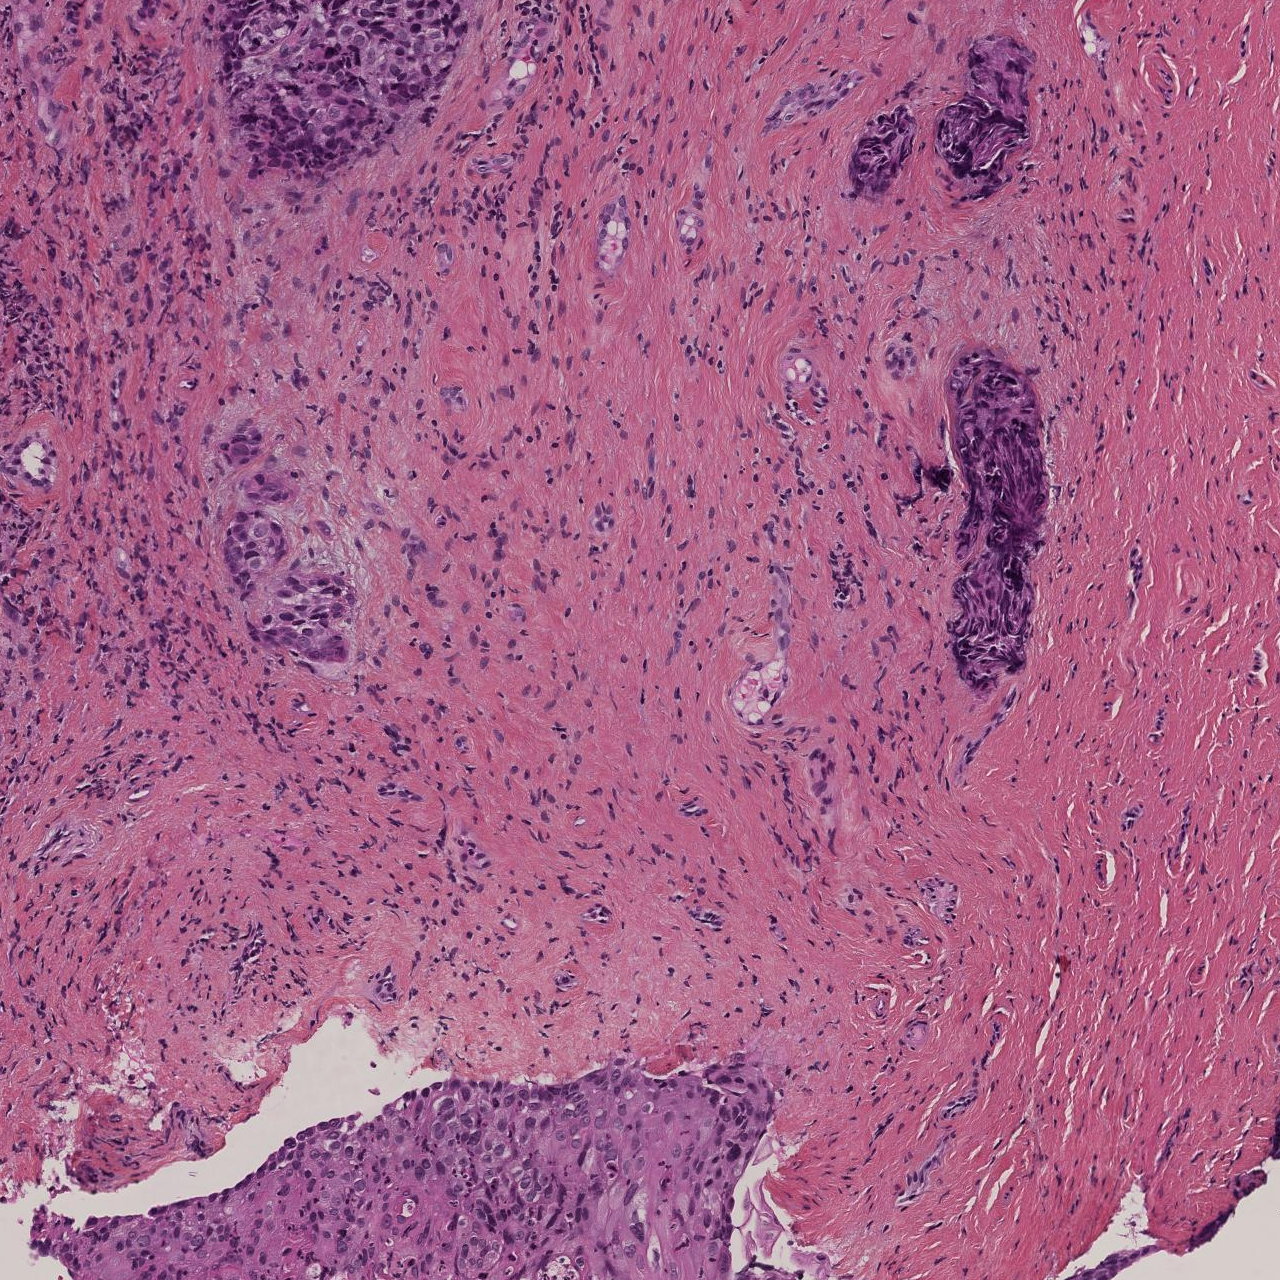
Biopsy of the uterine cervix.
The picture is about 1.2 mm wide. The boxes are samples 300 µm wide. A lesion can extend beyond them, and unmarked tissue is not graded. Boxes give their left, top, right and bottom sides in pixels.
Invasive squamous carcinoma: left=84, top=347, right=415, bottom=678; left=813, top=378, right=1145, bottom=709